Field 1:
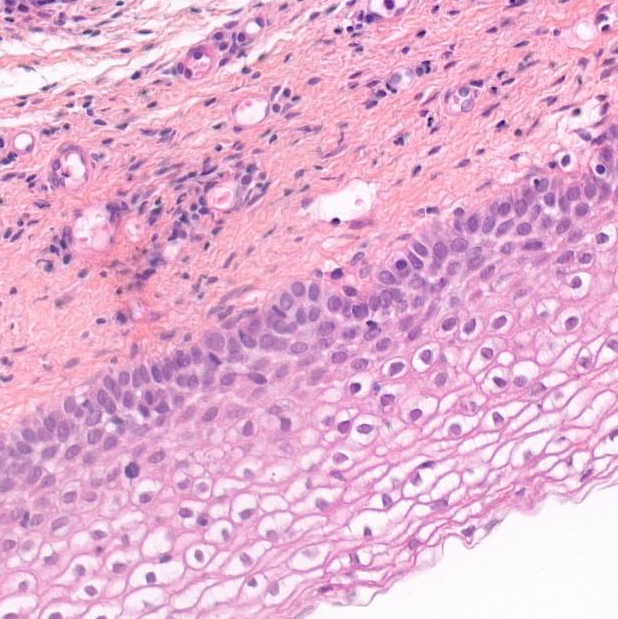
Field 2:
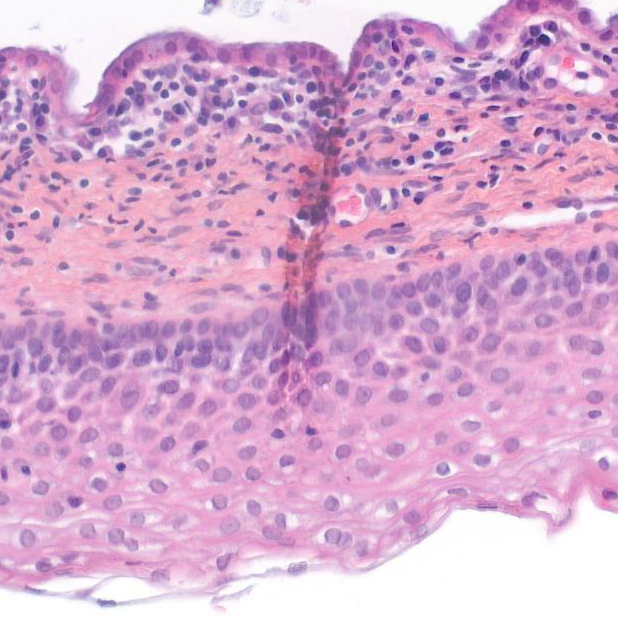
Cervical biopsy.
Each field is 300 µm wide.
Field 1: benign (normal or subnormal).
Field 2: benign (normal or subnormal).